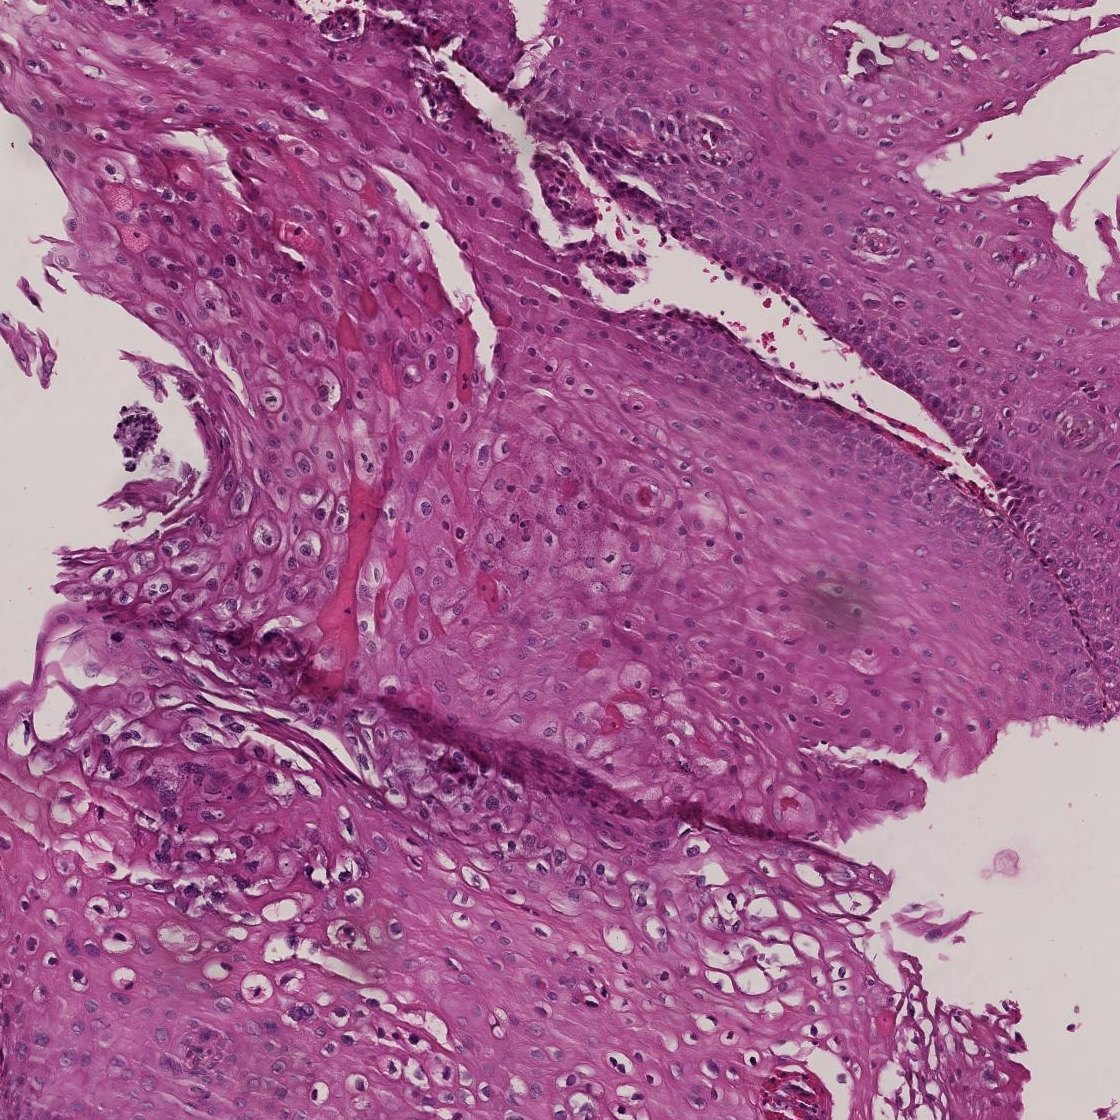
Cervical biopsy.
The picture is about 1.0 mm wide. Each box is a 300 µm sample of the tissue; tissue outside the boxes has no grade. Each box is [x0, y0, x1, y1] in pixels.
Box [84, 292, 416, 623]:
LSIL (low-grade squamous intraepithelial lesion).
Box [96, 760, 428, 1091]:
LSIL (low-grade squamous intraepithelial lesion).
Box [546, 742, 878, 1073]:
LSIL (low-grade squamous intraepithelial lesion).